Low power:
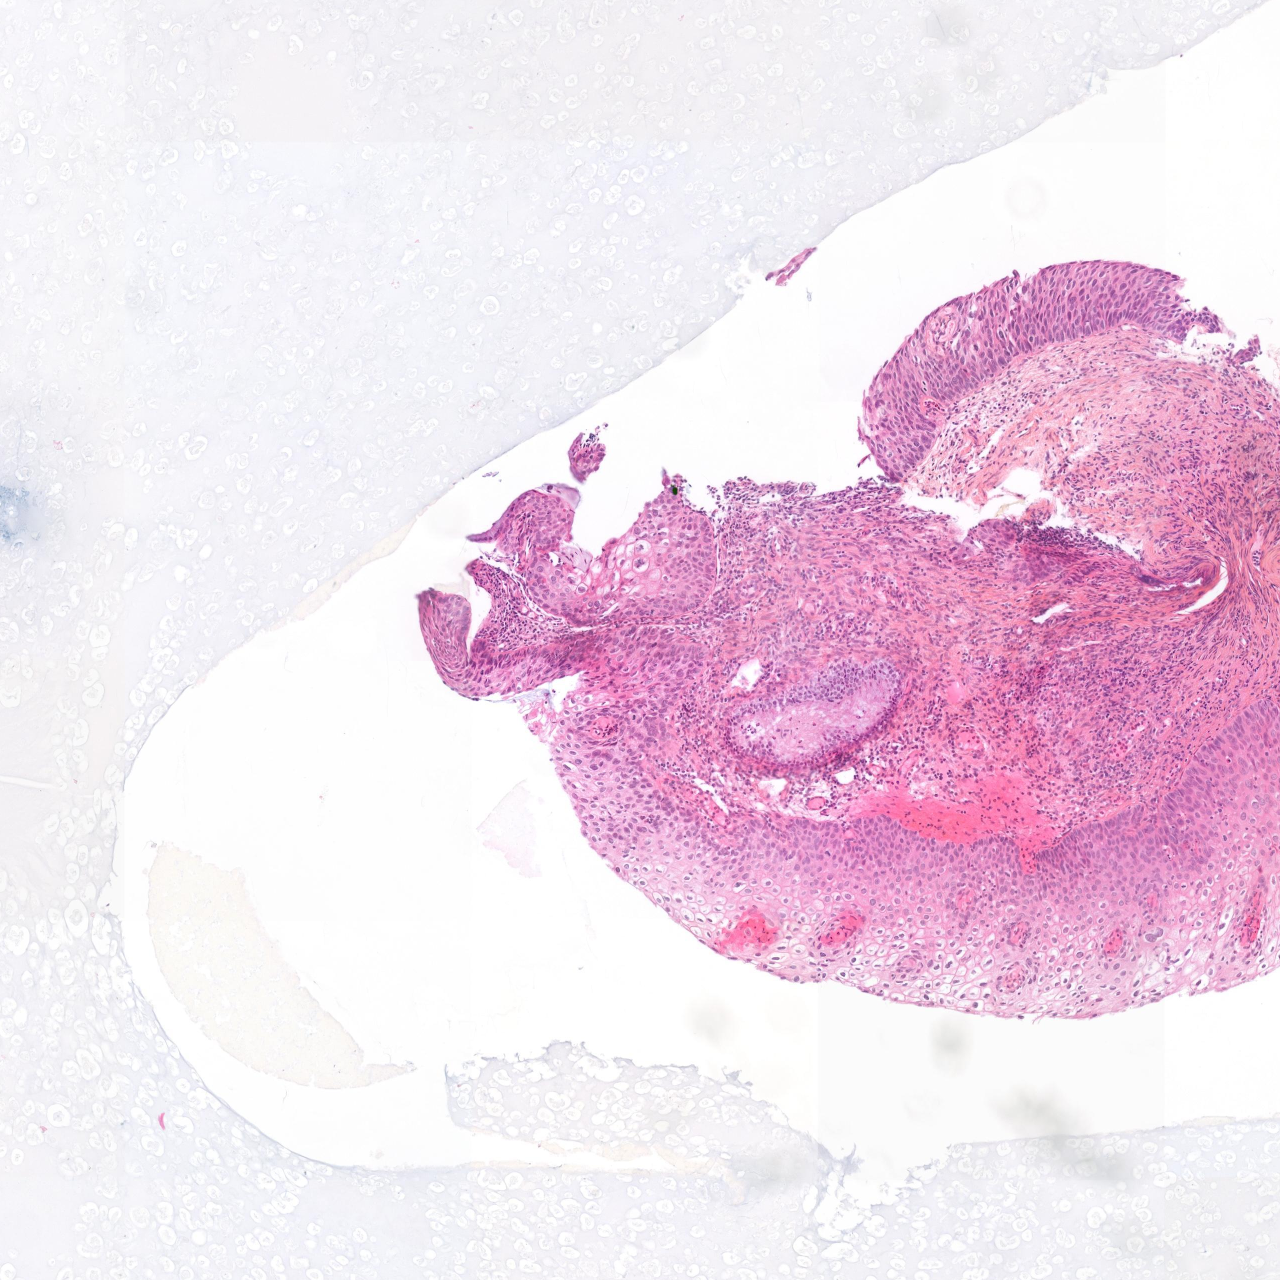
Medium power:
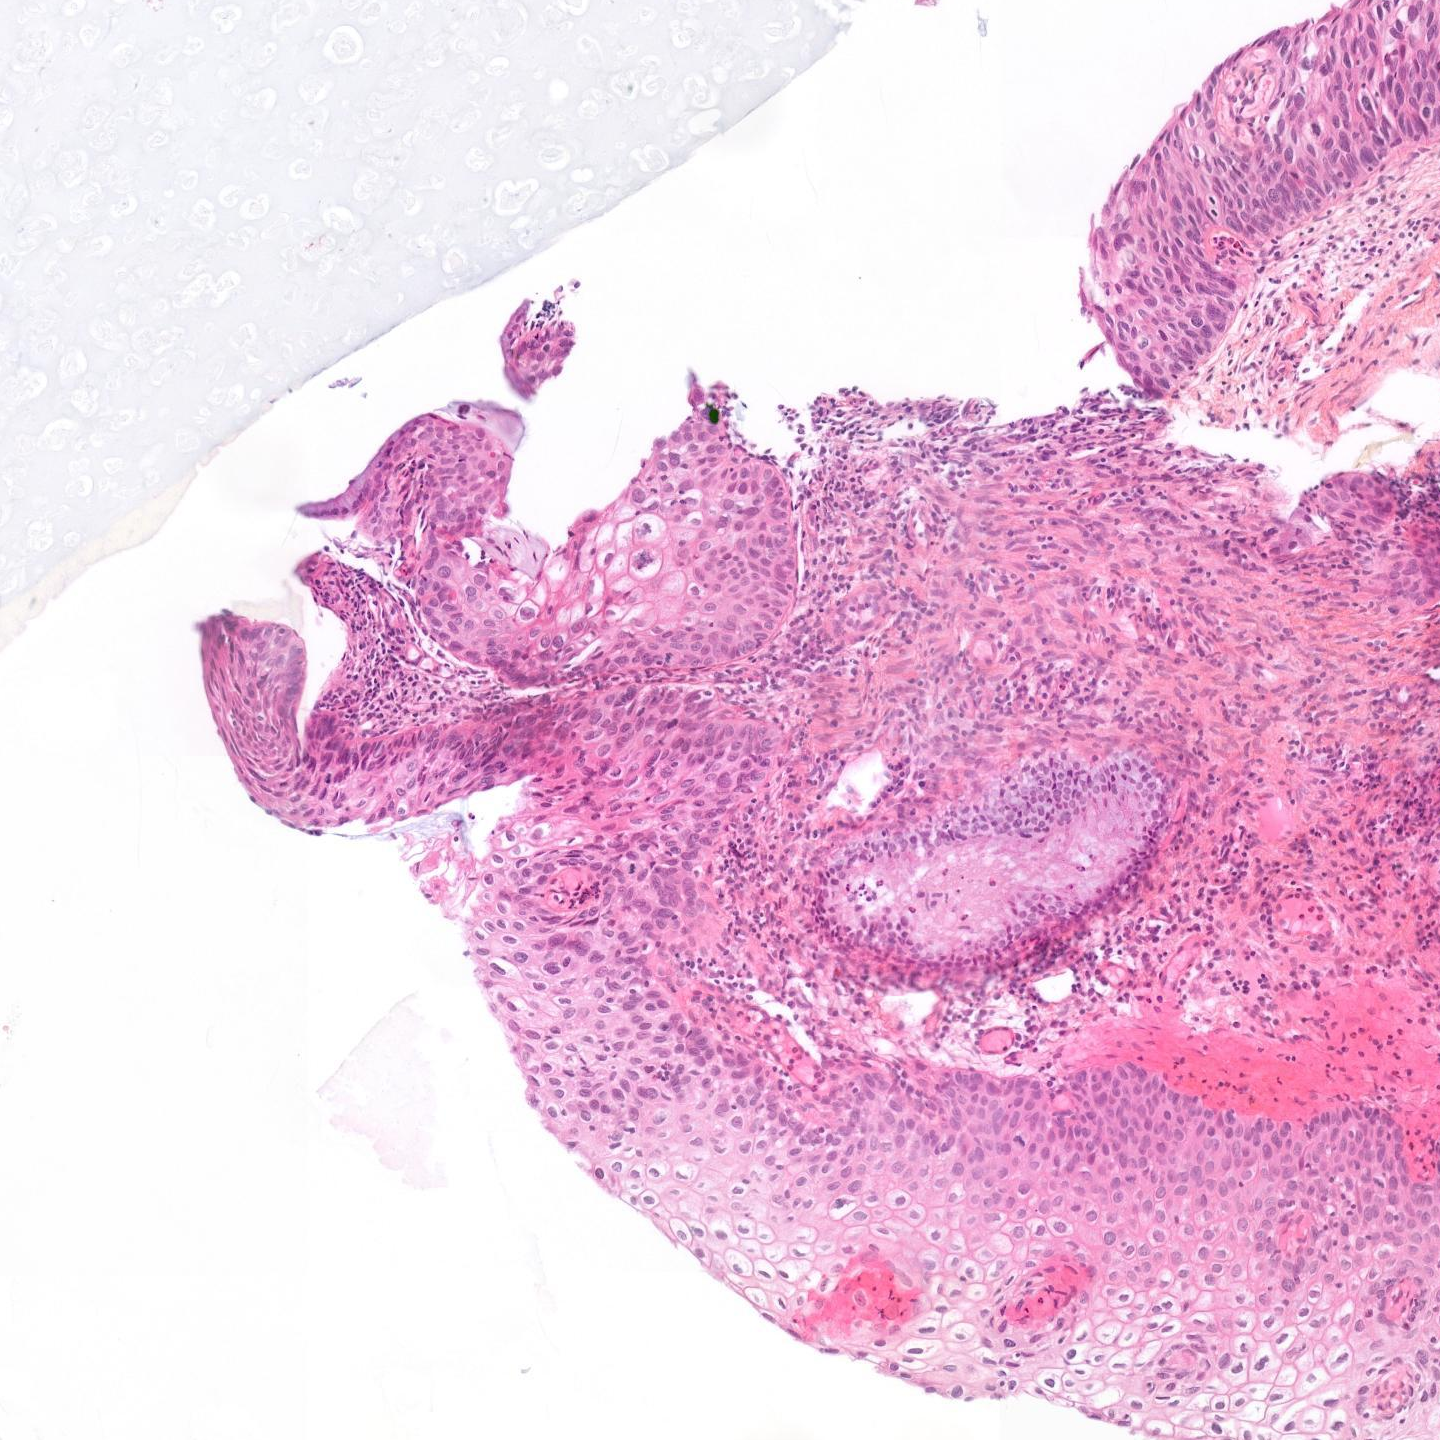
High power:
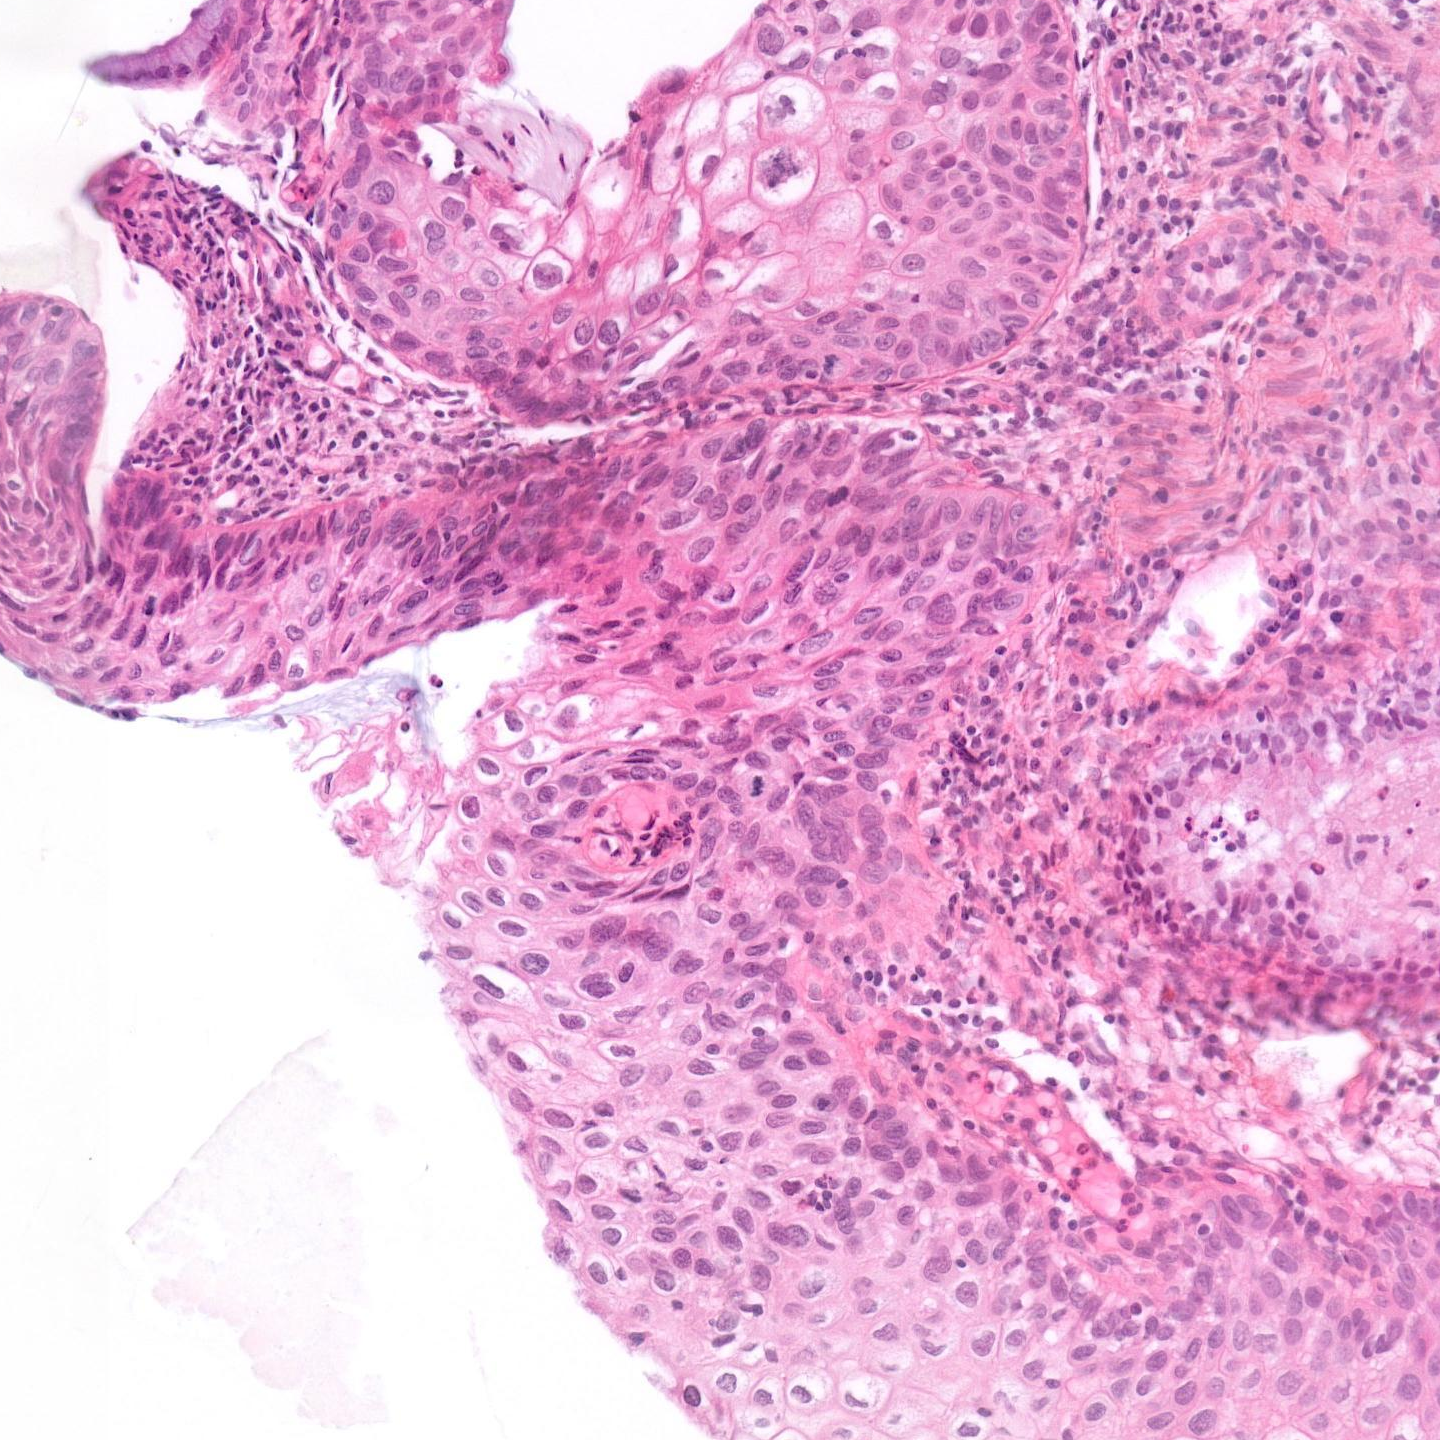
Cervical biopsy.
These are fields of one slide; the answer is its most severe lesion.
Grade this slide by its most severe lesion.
Slide grade: HSIL (high-grade squamous intraepithelial lesion).